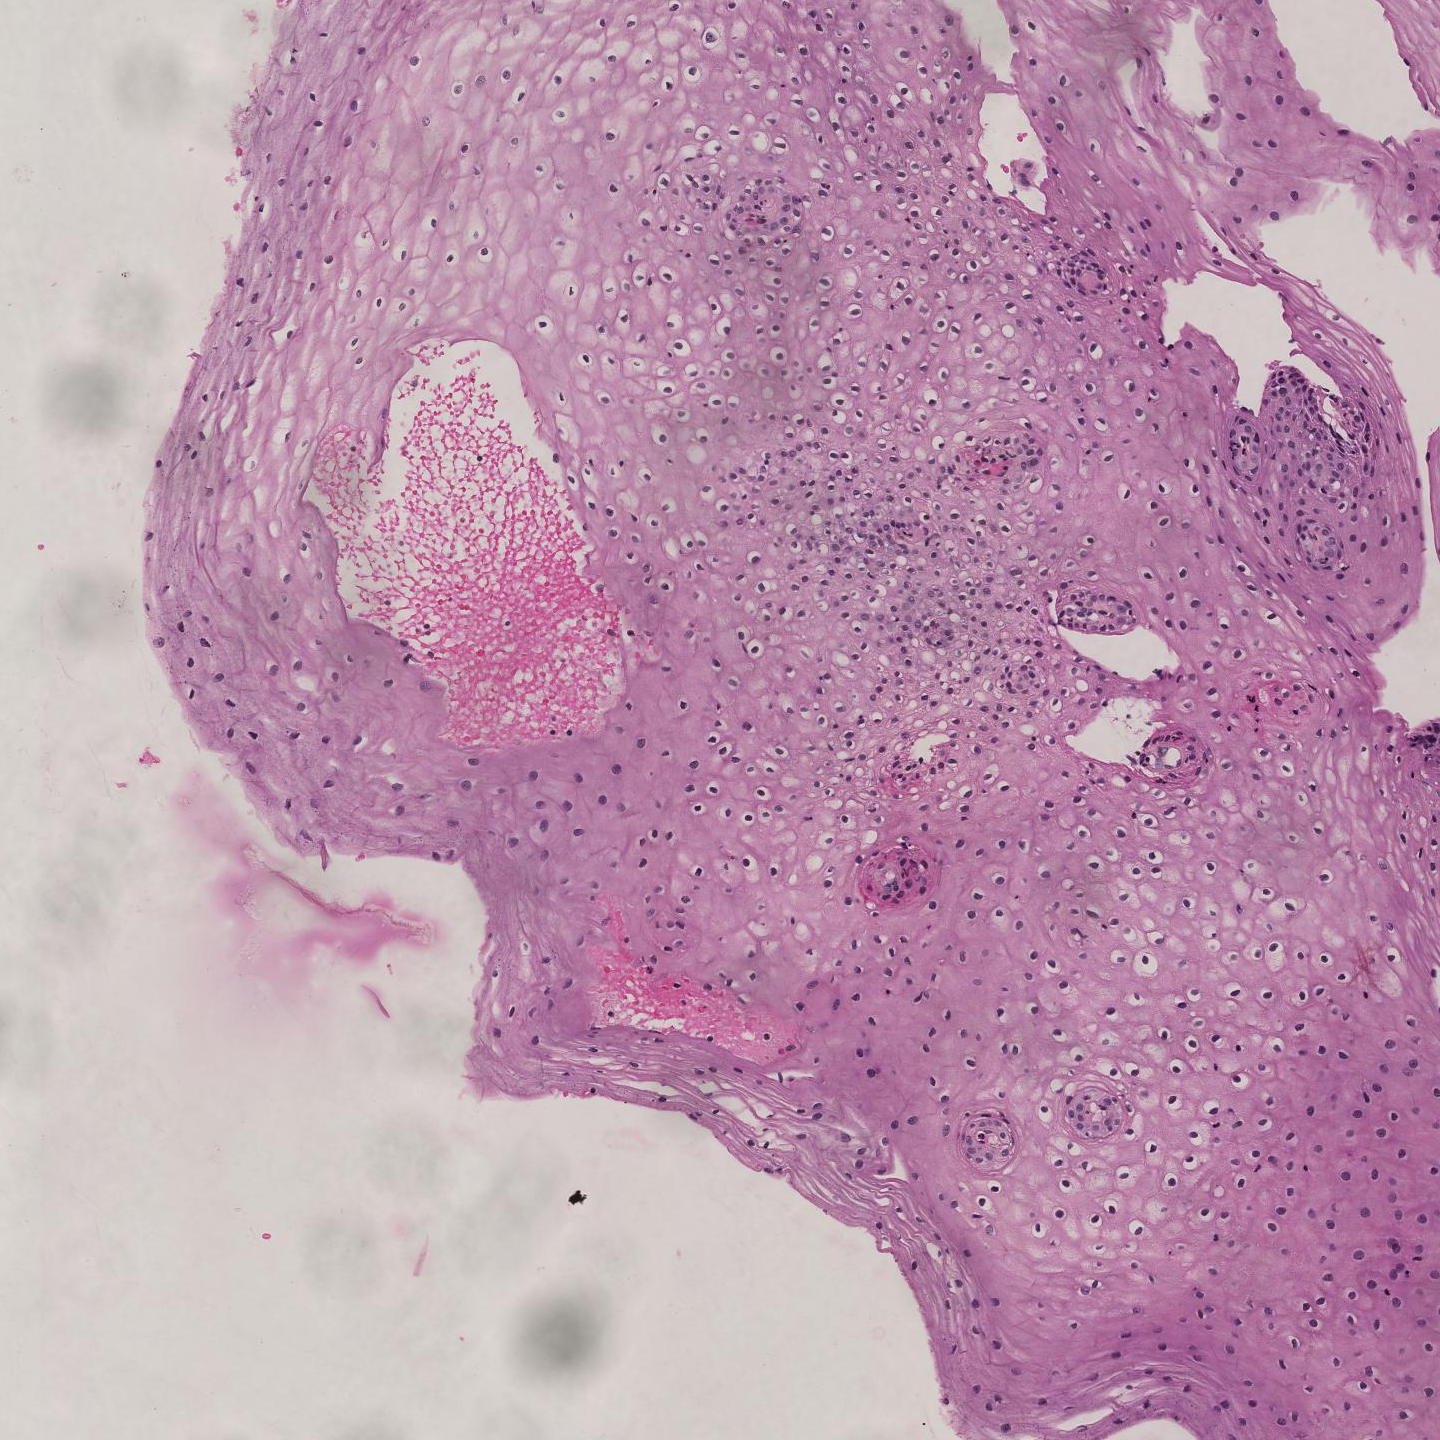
Cervical biopsy.
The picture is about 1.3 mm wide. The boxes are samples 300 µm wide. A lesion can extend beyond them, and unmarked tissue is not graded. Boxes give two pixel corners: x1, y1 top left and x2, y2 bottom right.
Benign: x1=614 y1=35 x2=946 y2=366; x1=756 y1=709 x2=1088 y2=1040